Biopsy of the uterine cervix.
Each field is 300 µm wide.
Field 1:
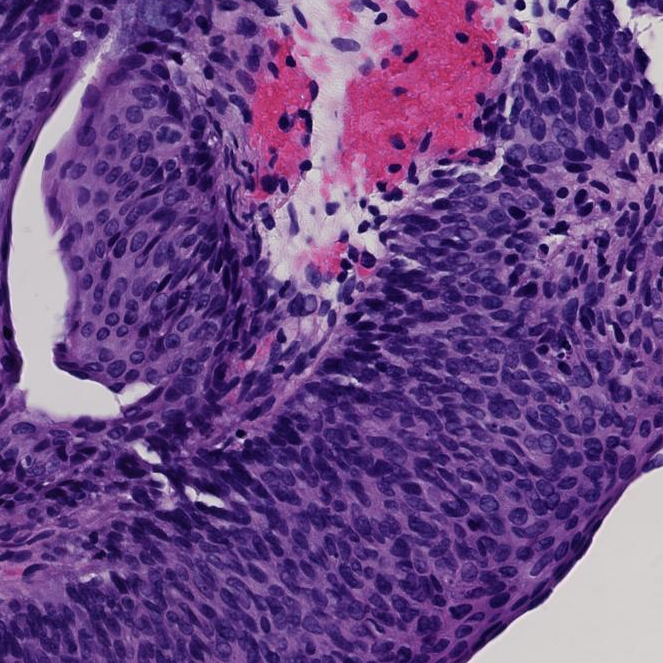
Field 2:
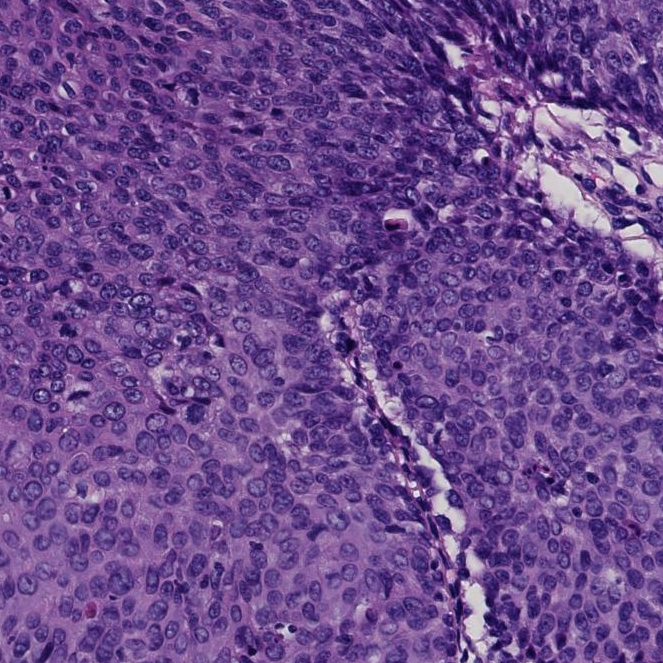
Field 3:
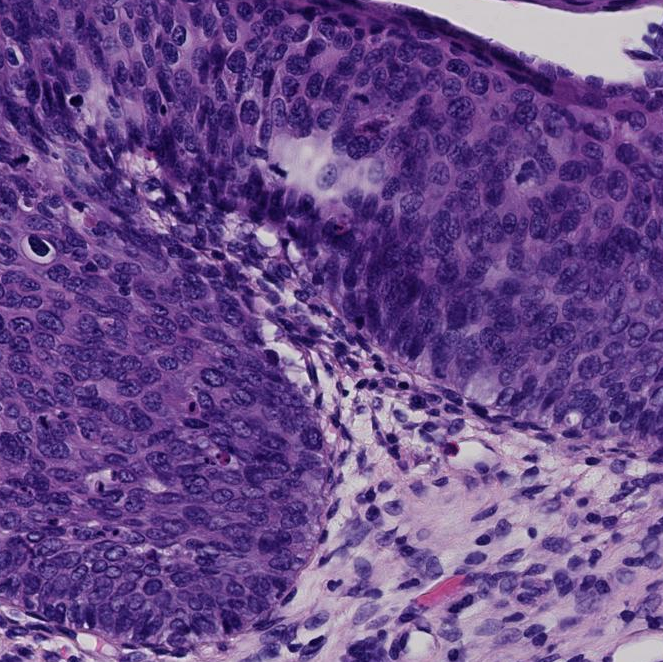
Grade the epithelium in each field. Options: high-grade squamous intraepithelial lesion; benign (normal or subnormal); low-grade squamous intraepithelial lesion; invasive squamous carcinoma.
Field 1: high-grade squamous intraepithelial lesion.
Field 2: high-grade squamous intraepithelial lesion.
Field 3: high-grade squamous intraepithelial lesion.